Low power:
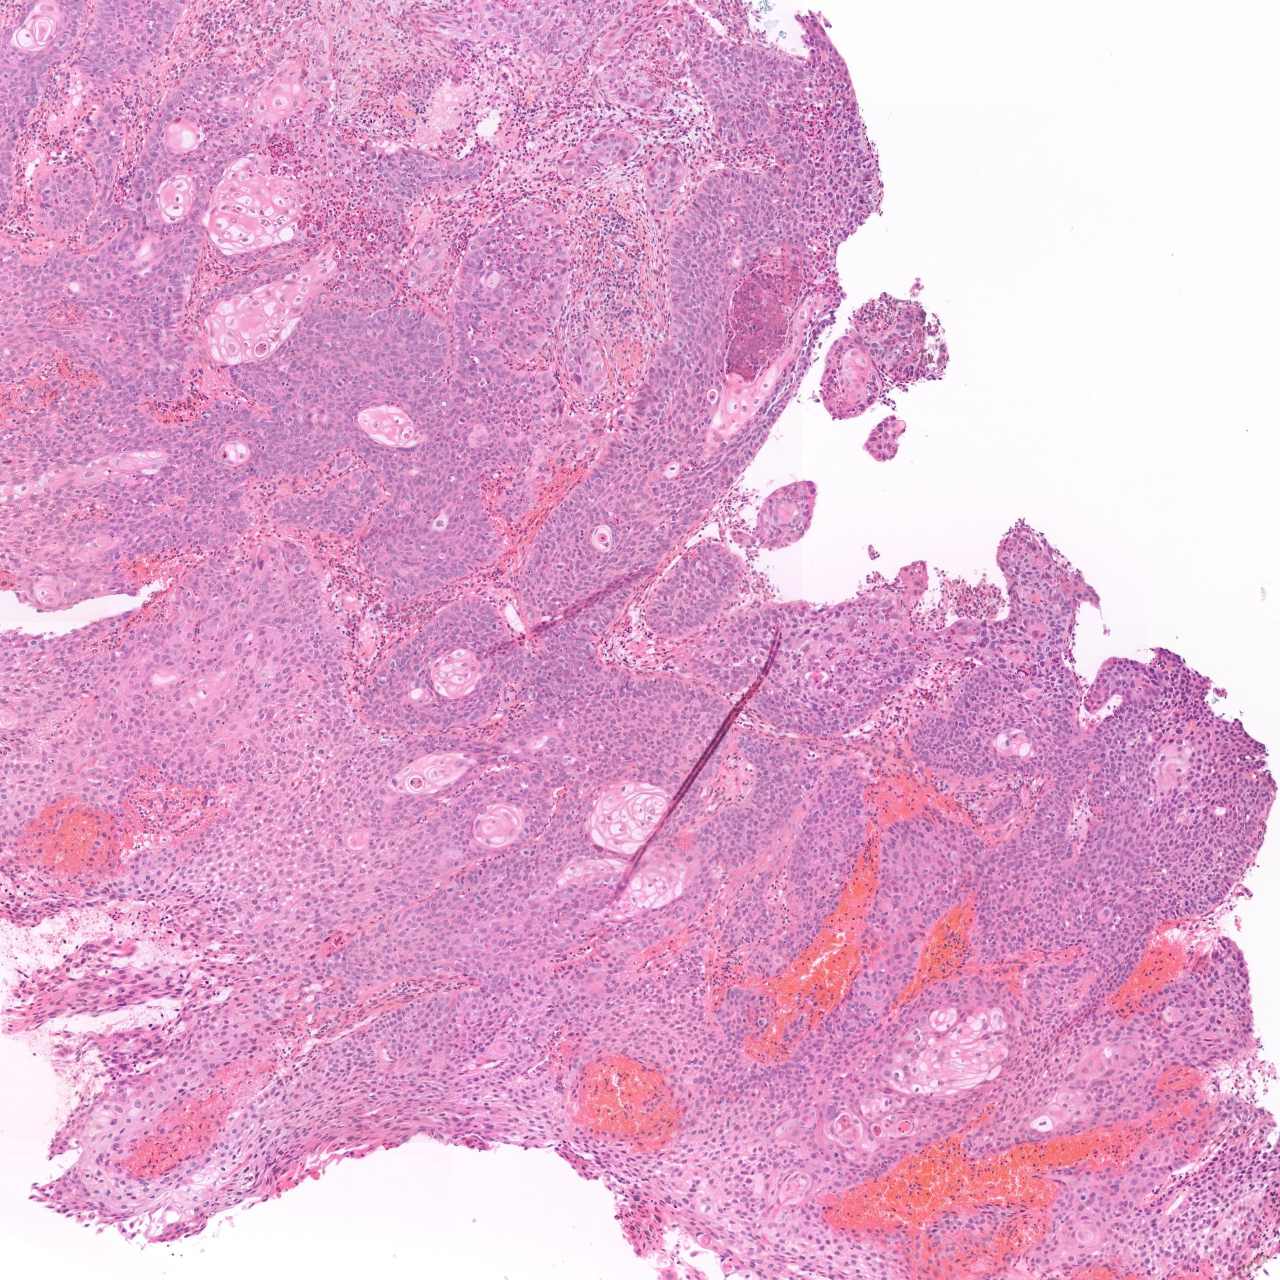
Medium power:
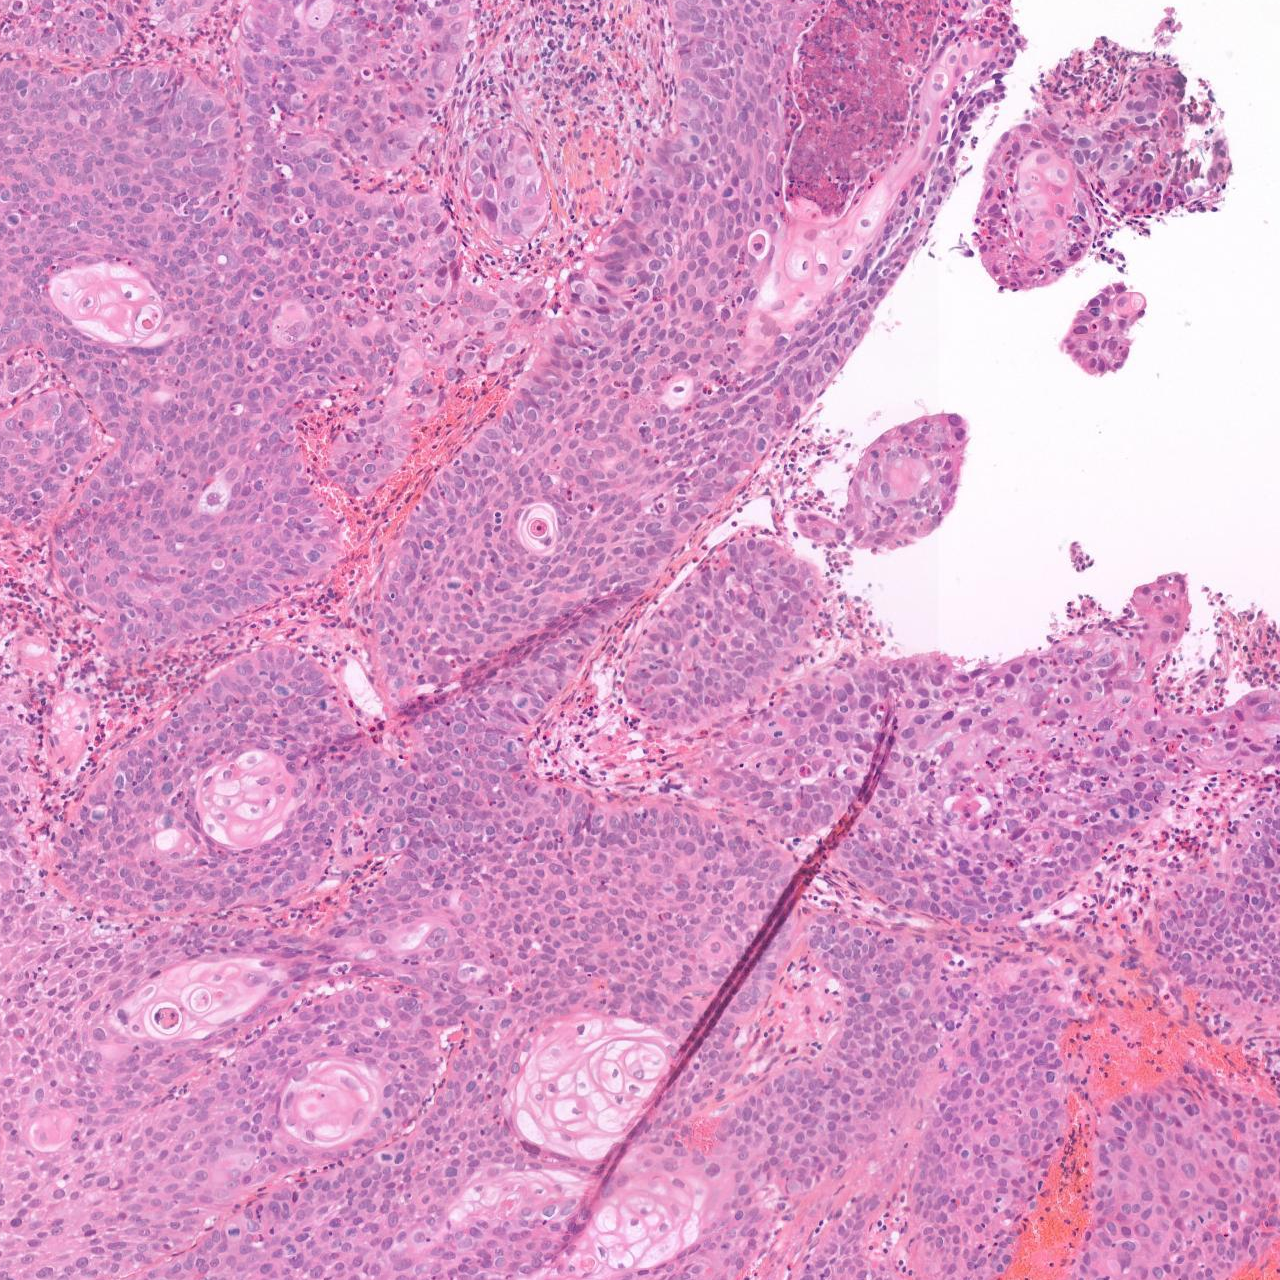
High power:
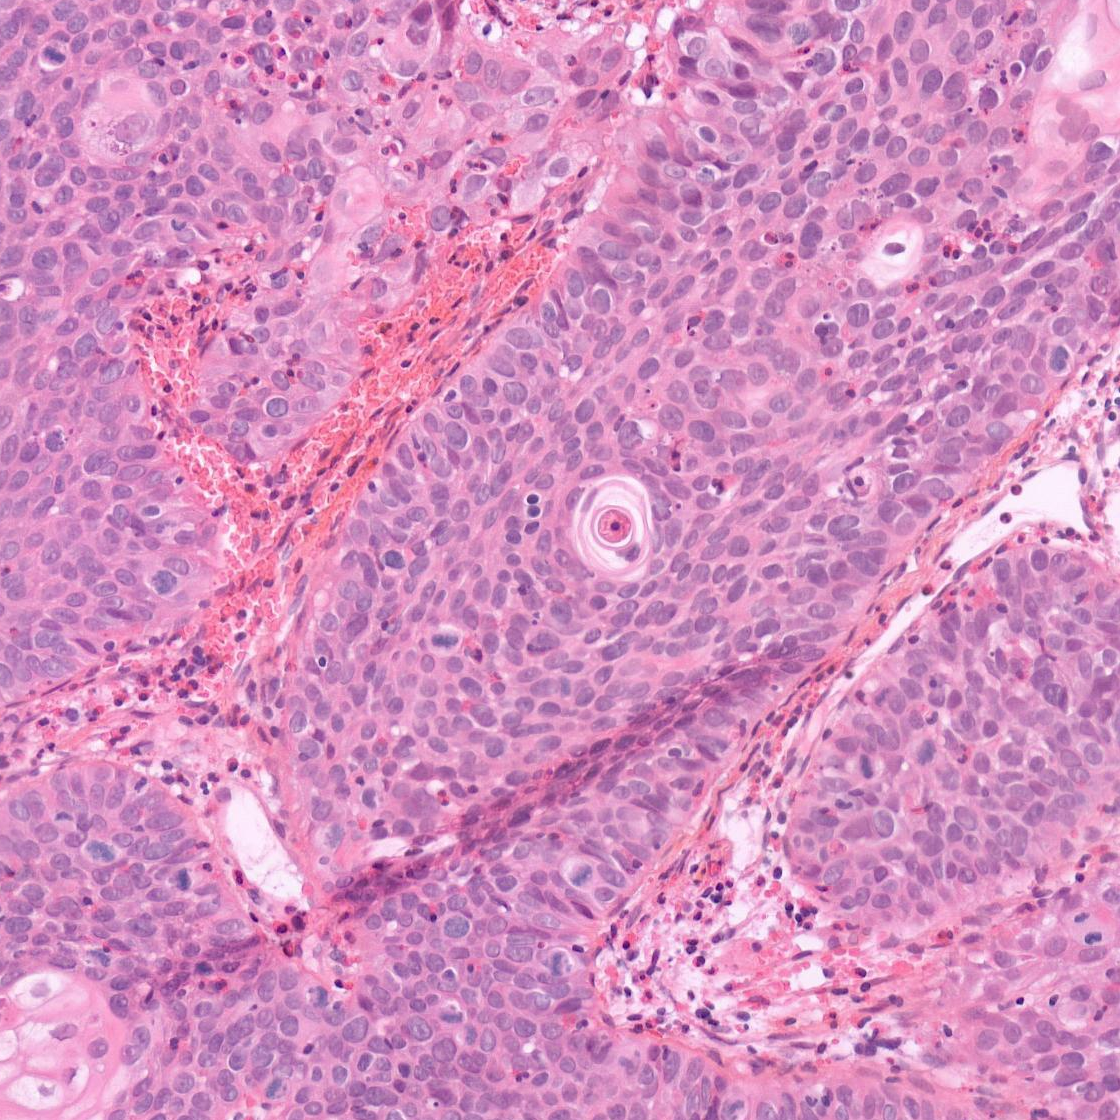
Biopsy of the uterine cervix.
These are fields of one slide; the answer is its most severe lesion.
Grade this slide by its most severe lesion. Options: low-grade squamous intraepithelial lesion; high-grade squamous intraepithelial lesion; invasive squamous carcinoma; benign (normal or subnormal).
Invasive squamous carcinoma.